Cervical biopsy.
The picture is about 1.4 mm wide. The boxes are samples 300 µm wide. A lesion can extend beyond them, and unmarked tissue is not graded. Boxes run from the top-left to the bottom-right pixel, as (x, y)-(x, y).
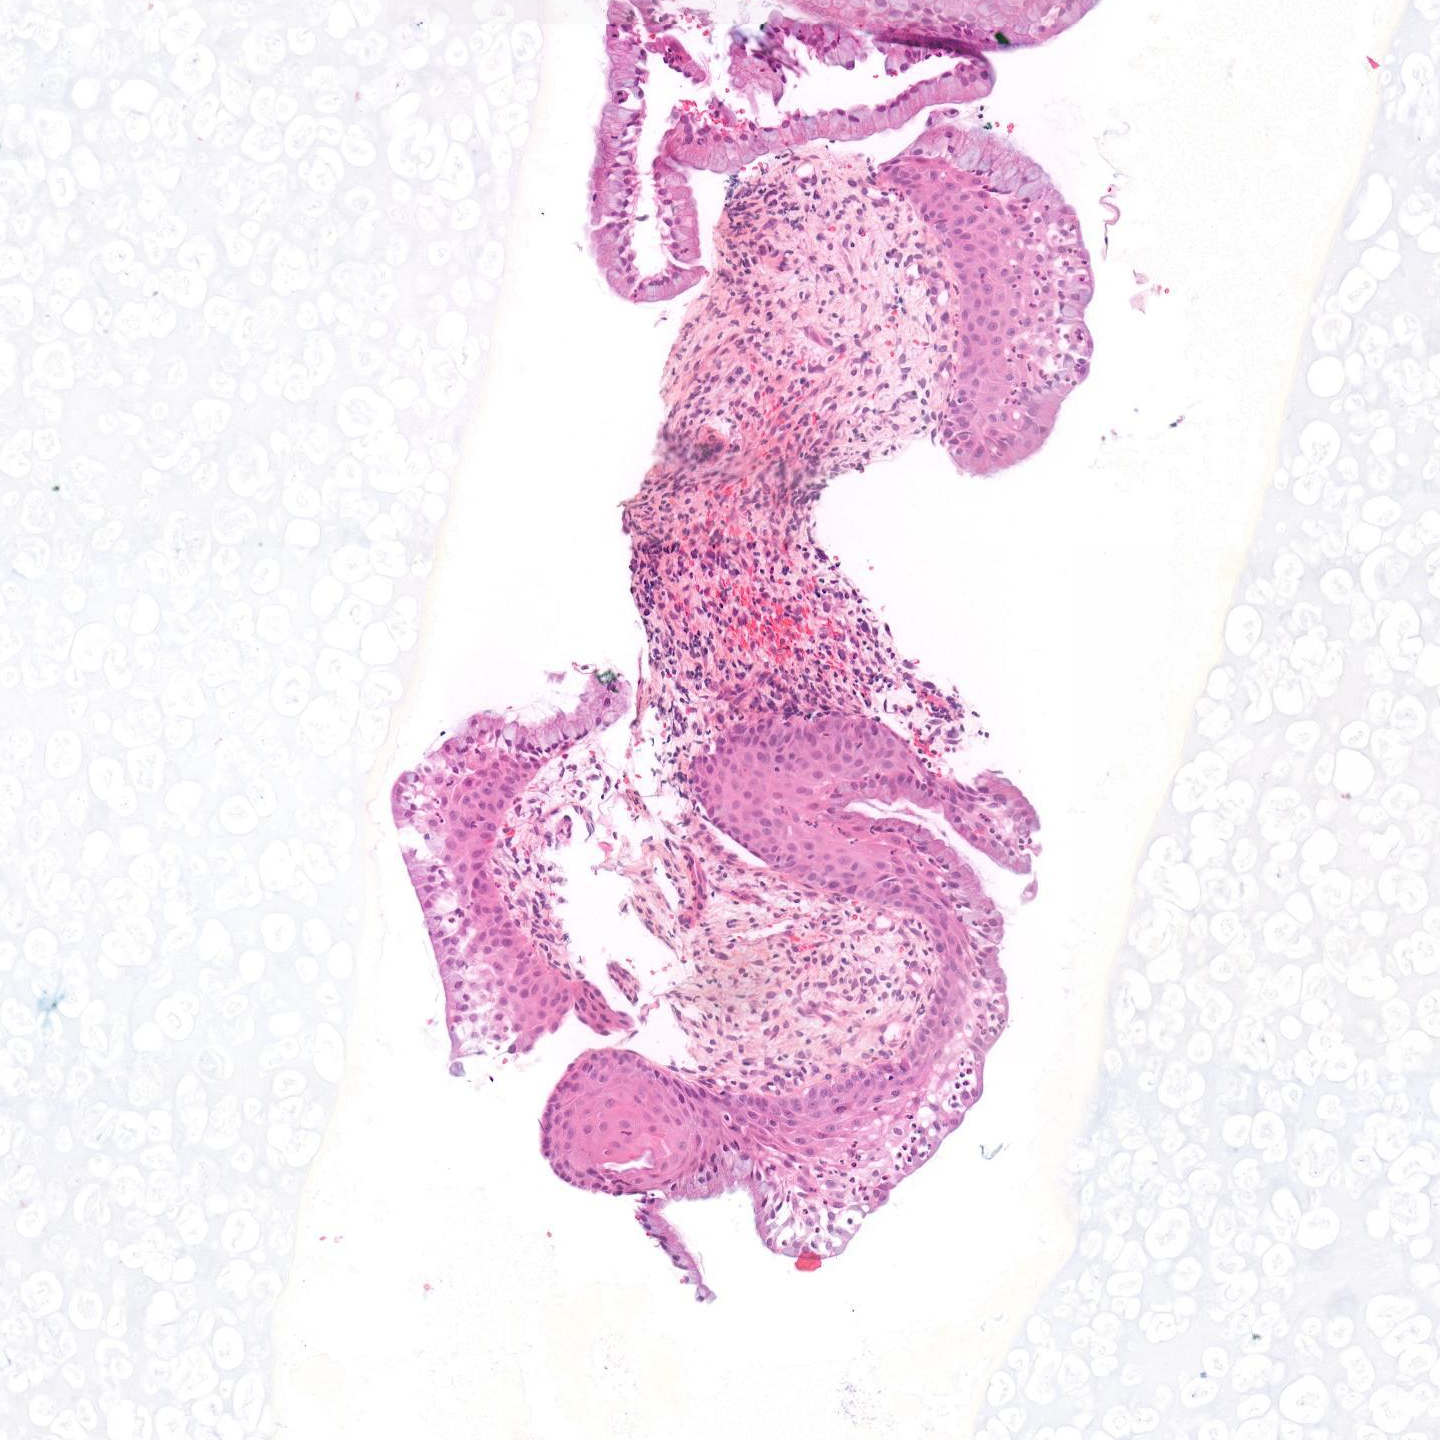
Benign: (805, 160)-(1115, 469); (541, 608)-(851, 917); (669, 940)-(979, 1249)